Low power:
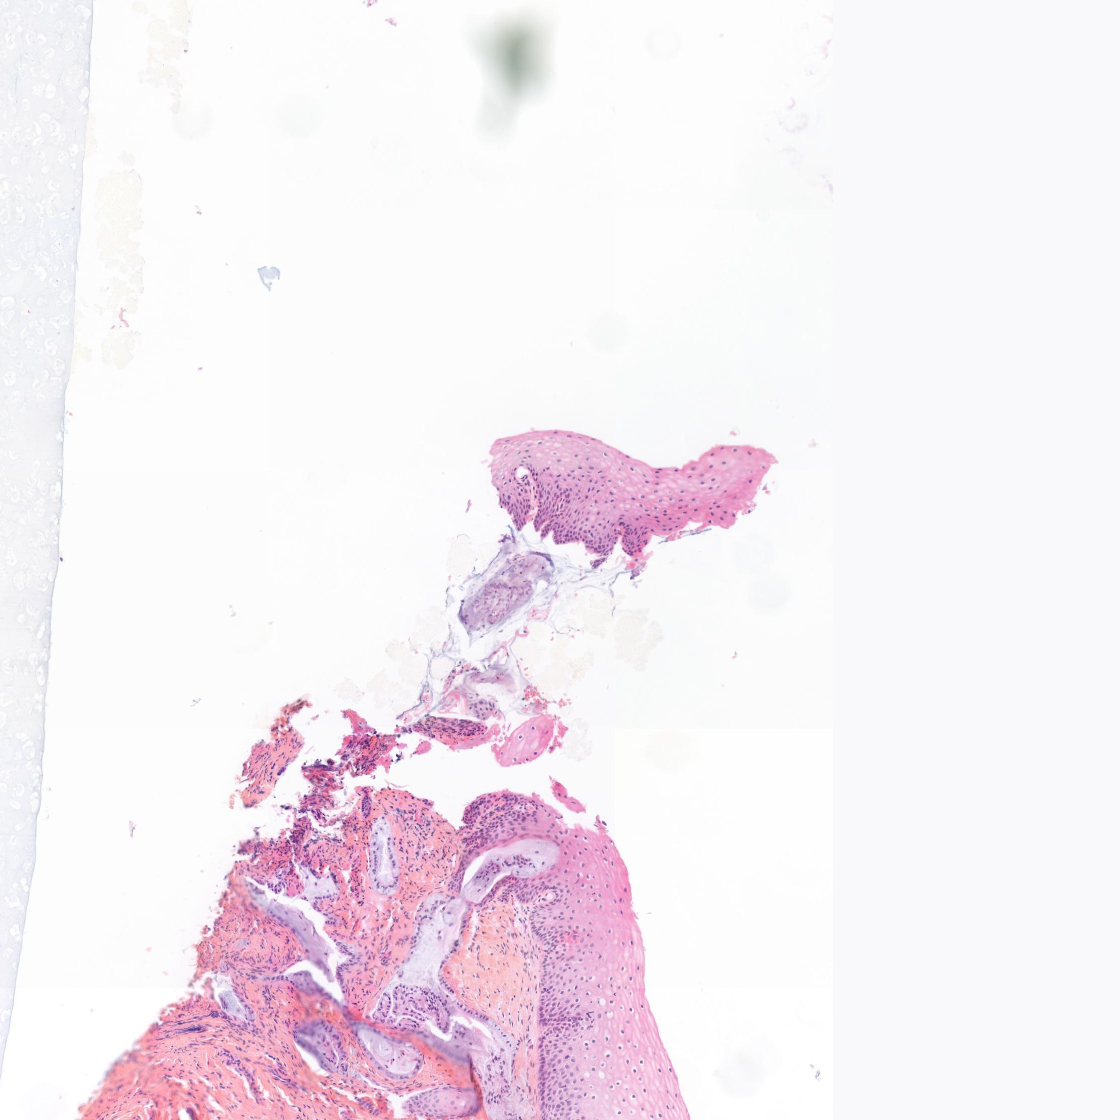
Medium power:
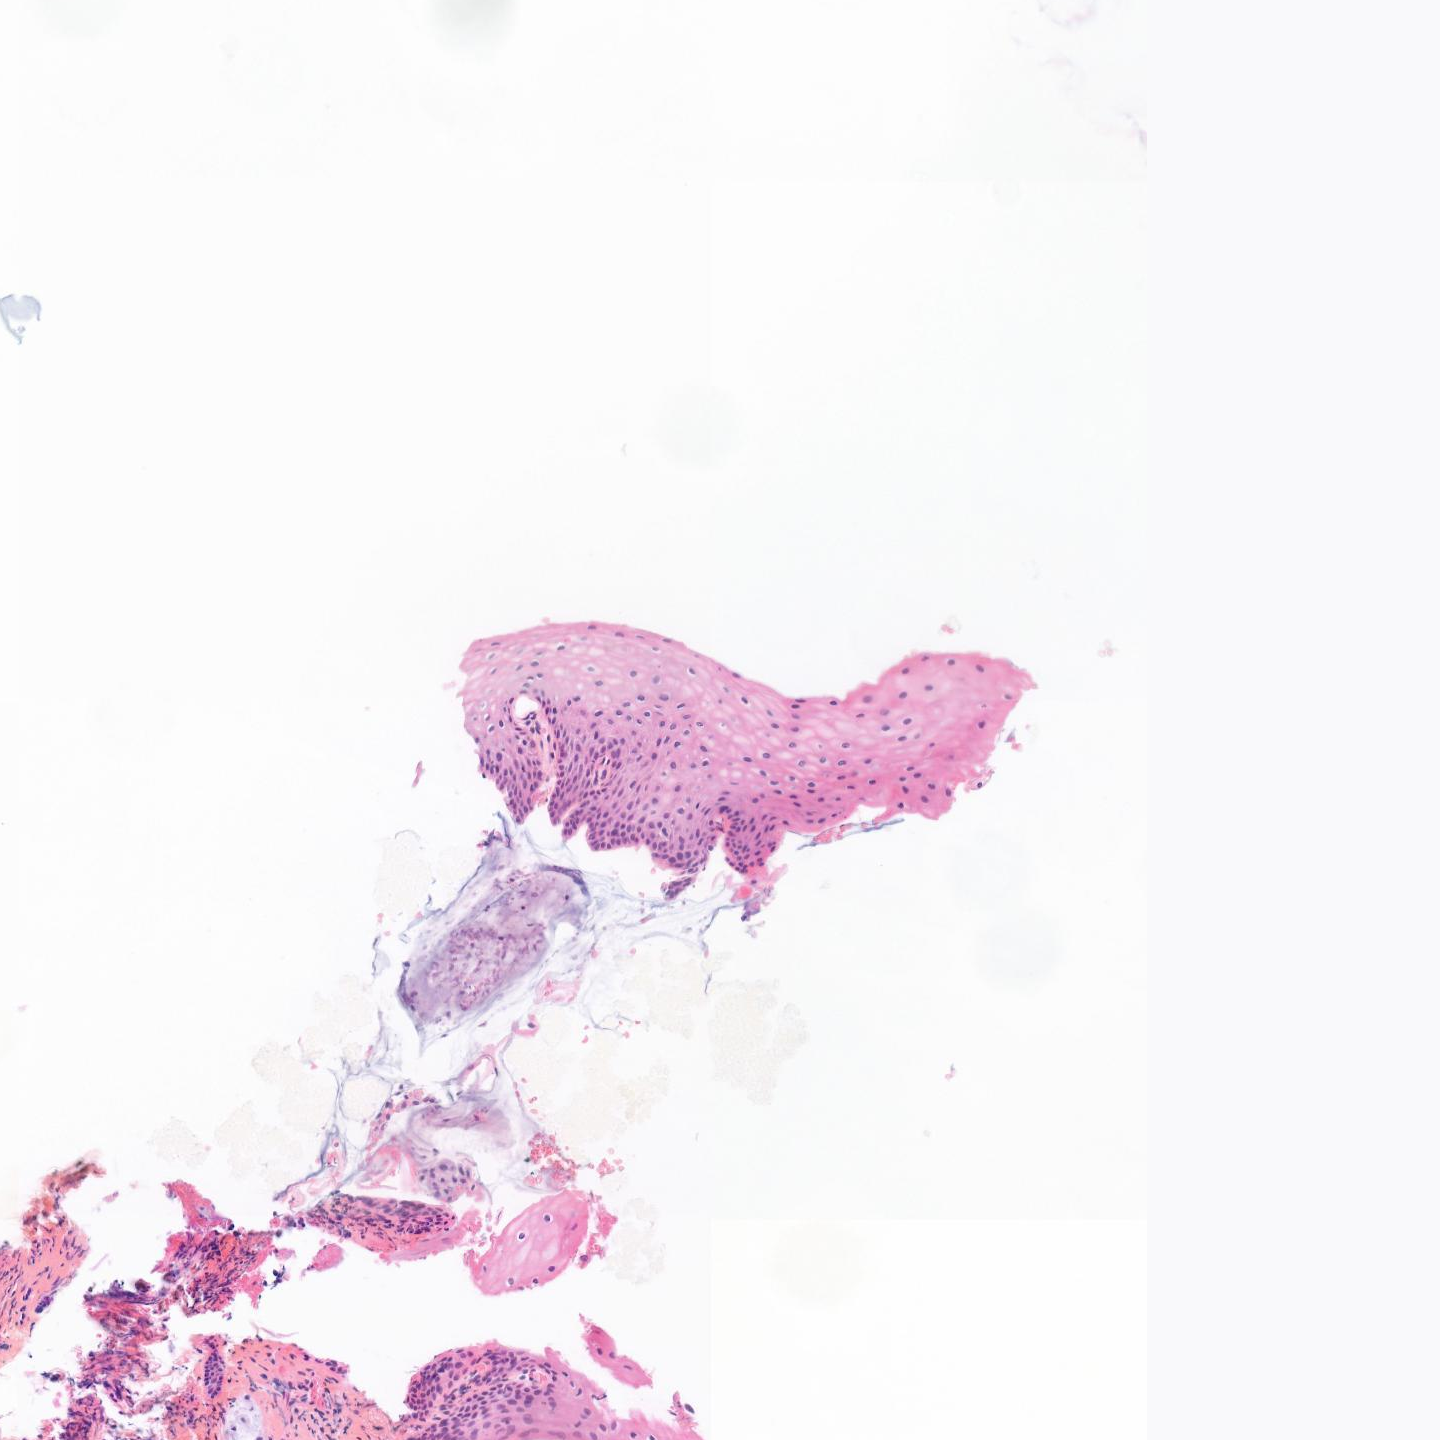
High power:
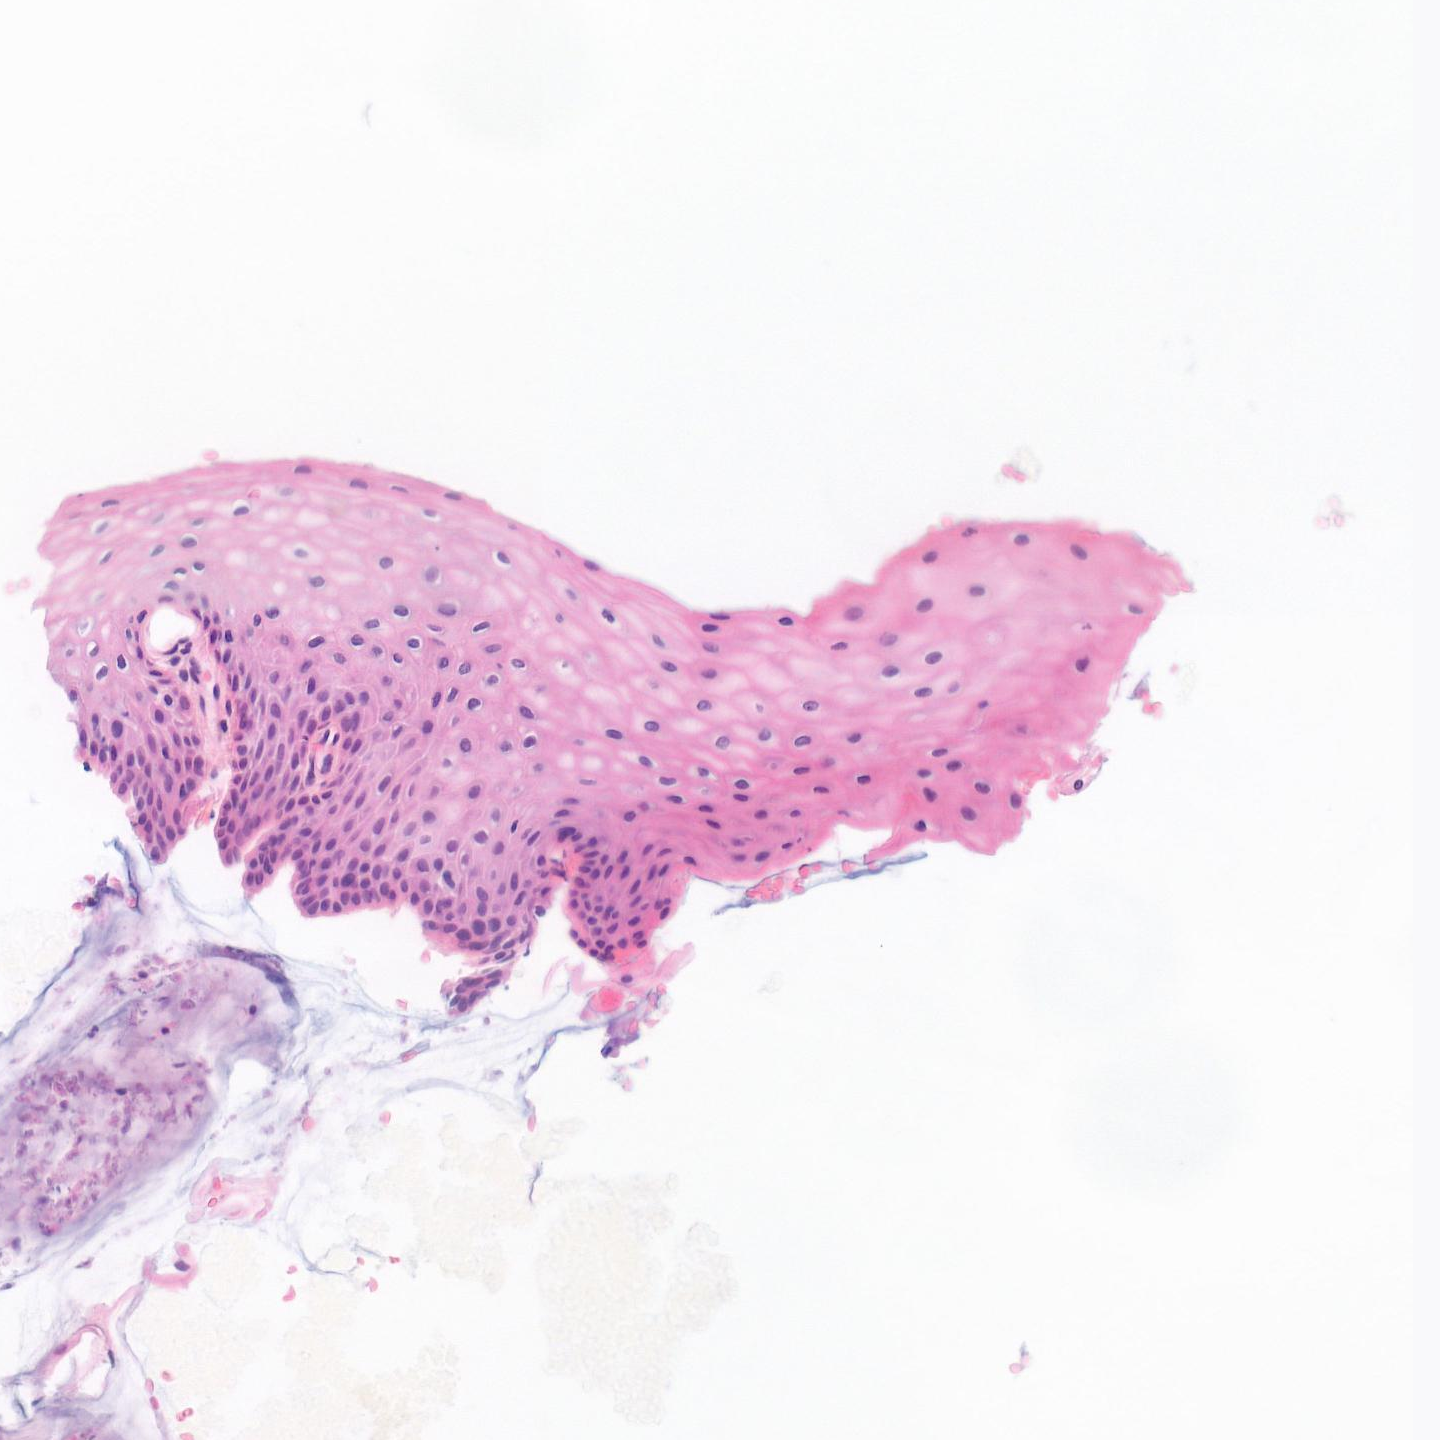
Biopsy of the uterine cervix.
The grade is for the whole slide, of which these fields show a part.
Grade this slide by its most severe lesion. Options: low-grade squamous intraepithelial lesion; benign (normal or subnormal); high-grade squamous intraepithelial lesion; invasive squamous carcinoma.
Low-grade squamous intraepithelial lesion.